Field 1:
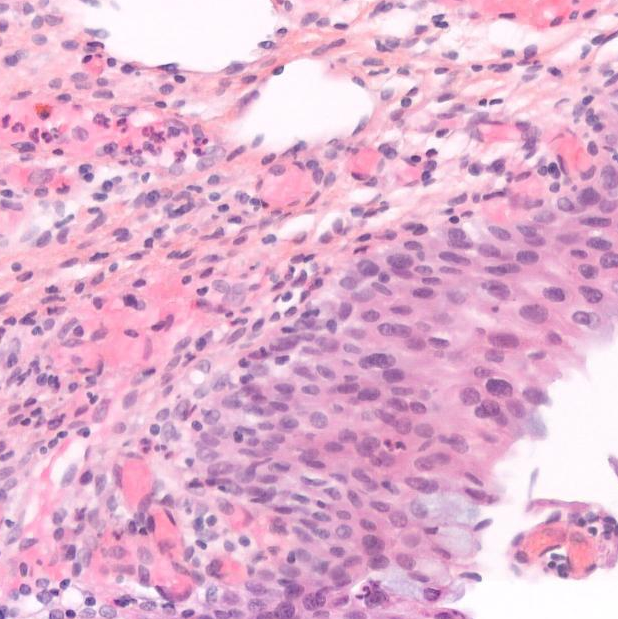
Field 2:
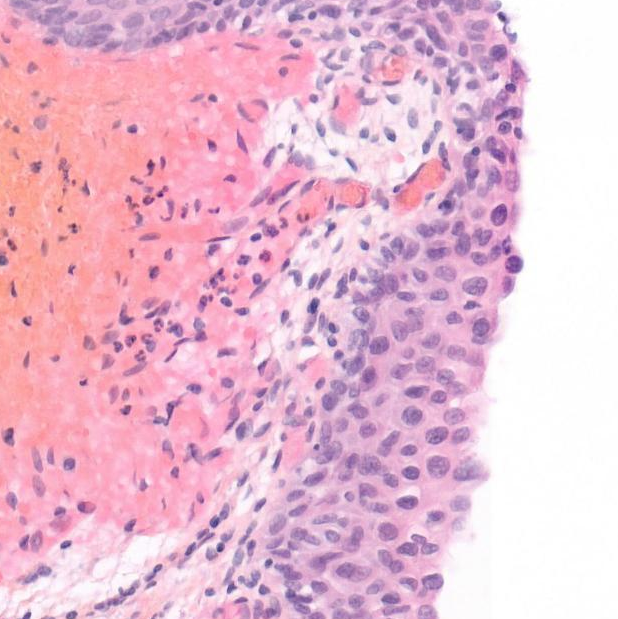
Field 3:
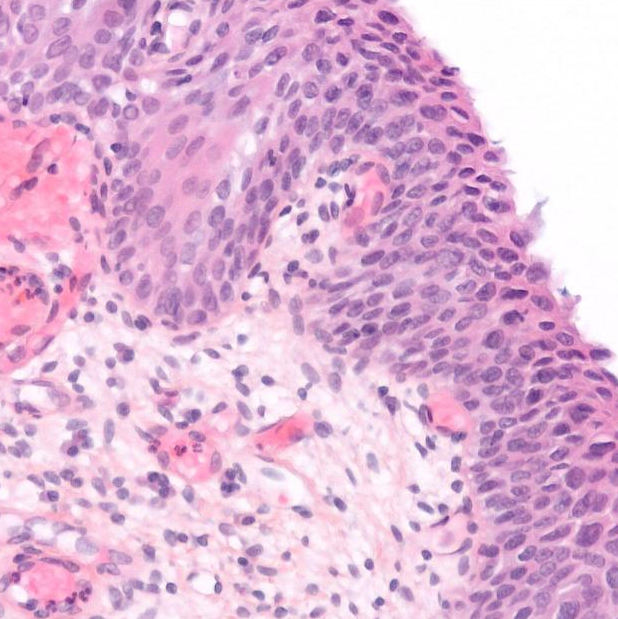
Cervical biopsy.
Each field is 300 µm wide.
Field 1: high-grade squamous intraepithelial lesion.
Field 2: high-grade squamous intraepithelial lesion.
Field 3: high-grade squamous intraepithelial lesion.